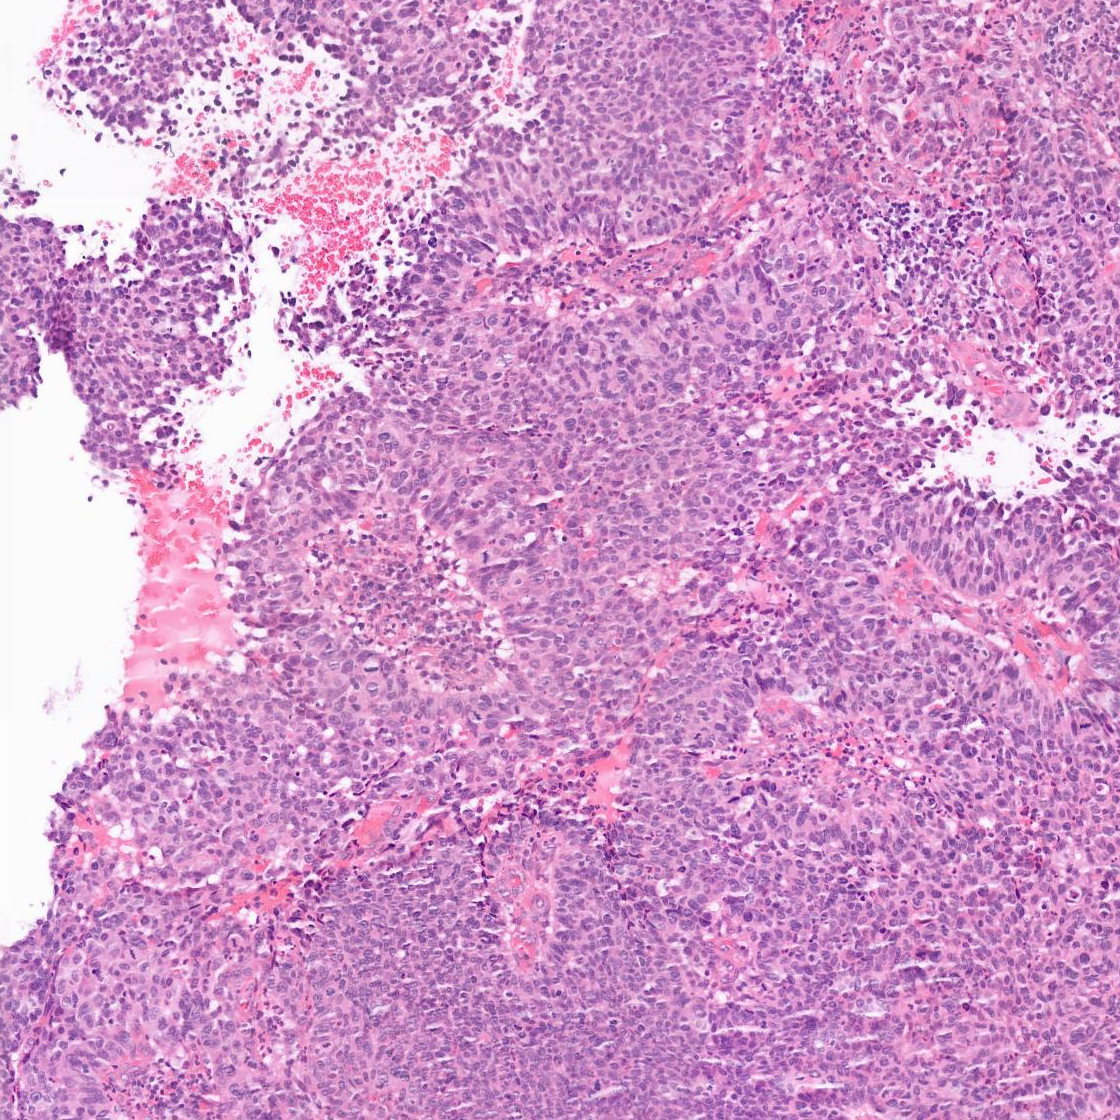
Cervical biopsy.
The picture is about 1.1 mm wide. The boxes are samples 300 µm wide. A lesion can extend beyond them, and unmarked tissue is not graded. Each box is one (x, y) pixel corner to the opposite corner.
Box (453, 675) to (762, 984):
Invasive squamous carcinoma.